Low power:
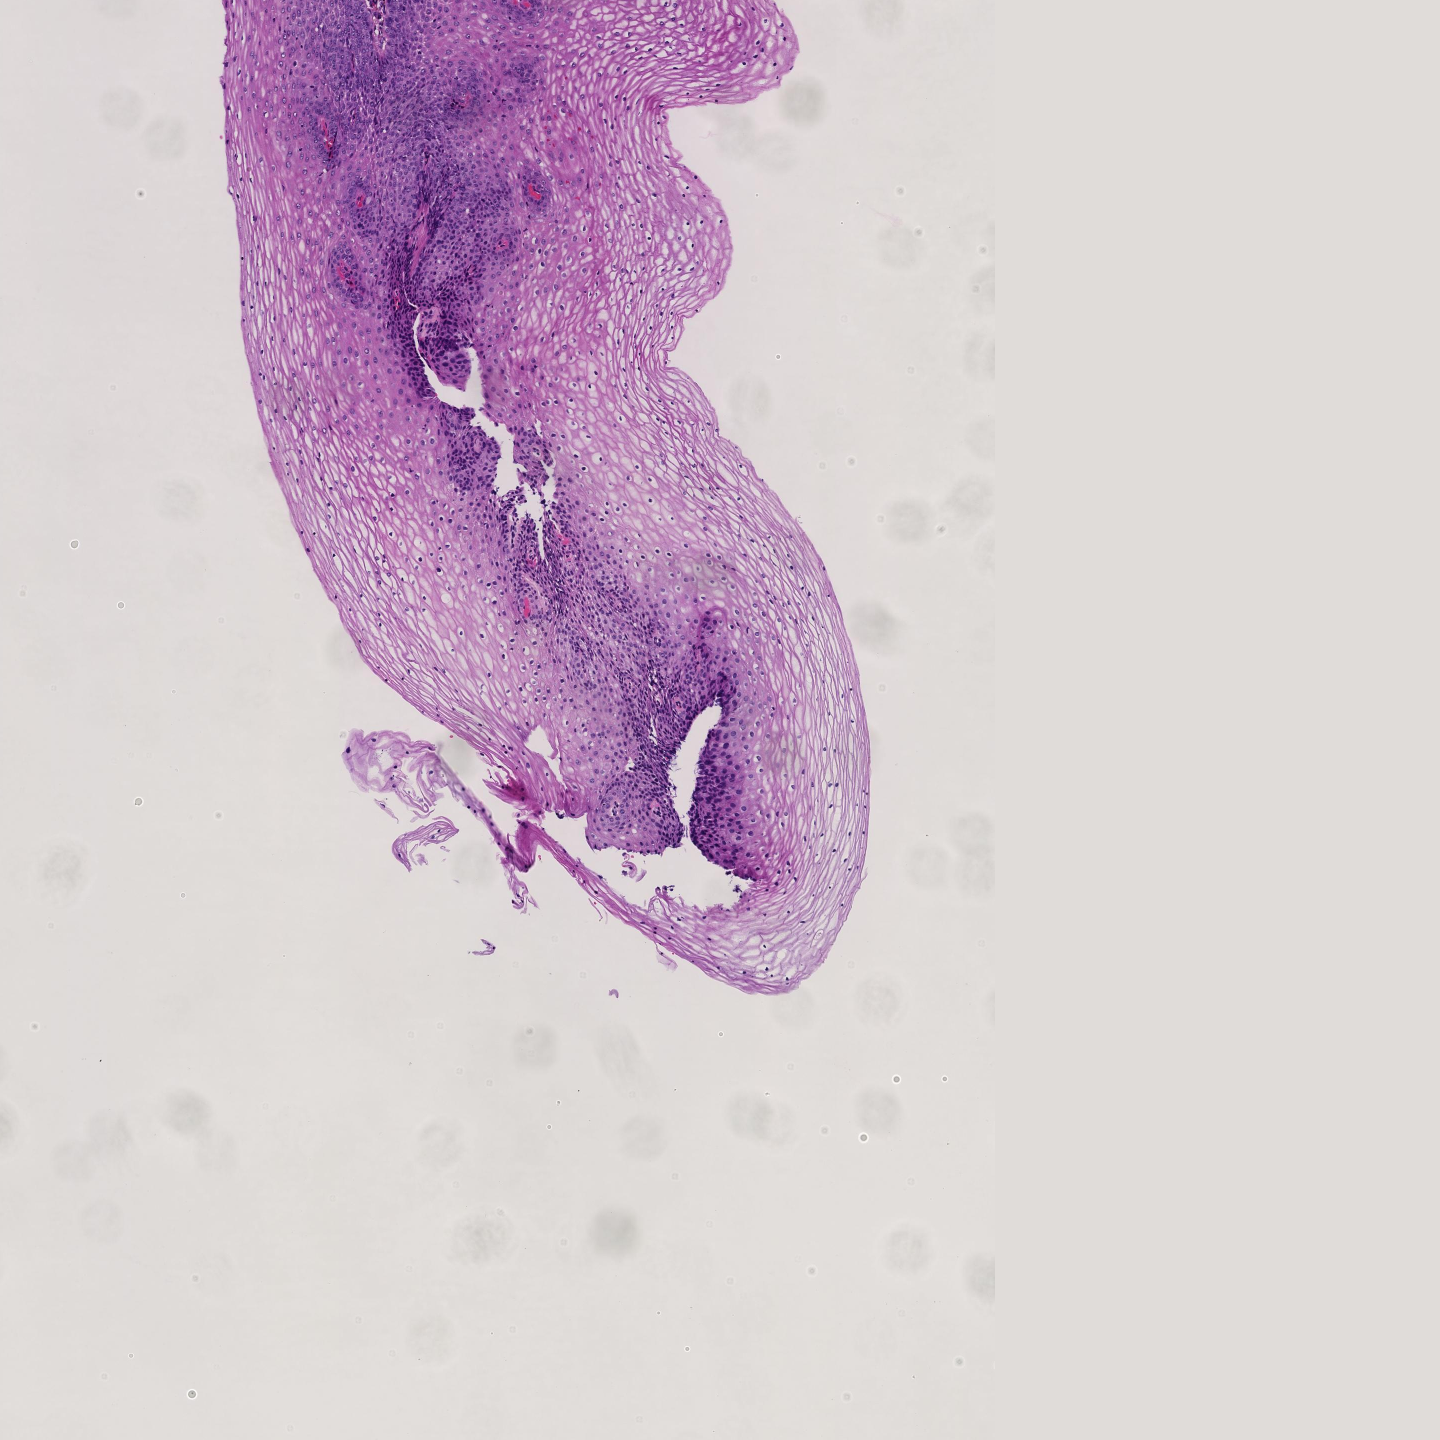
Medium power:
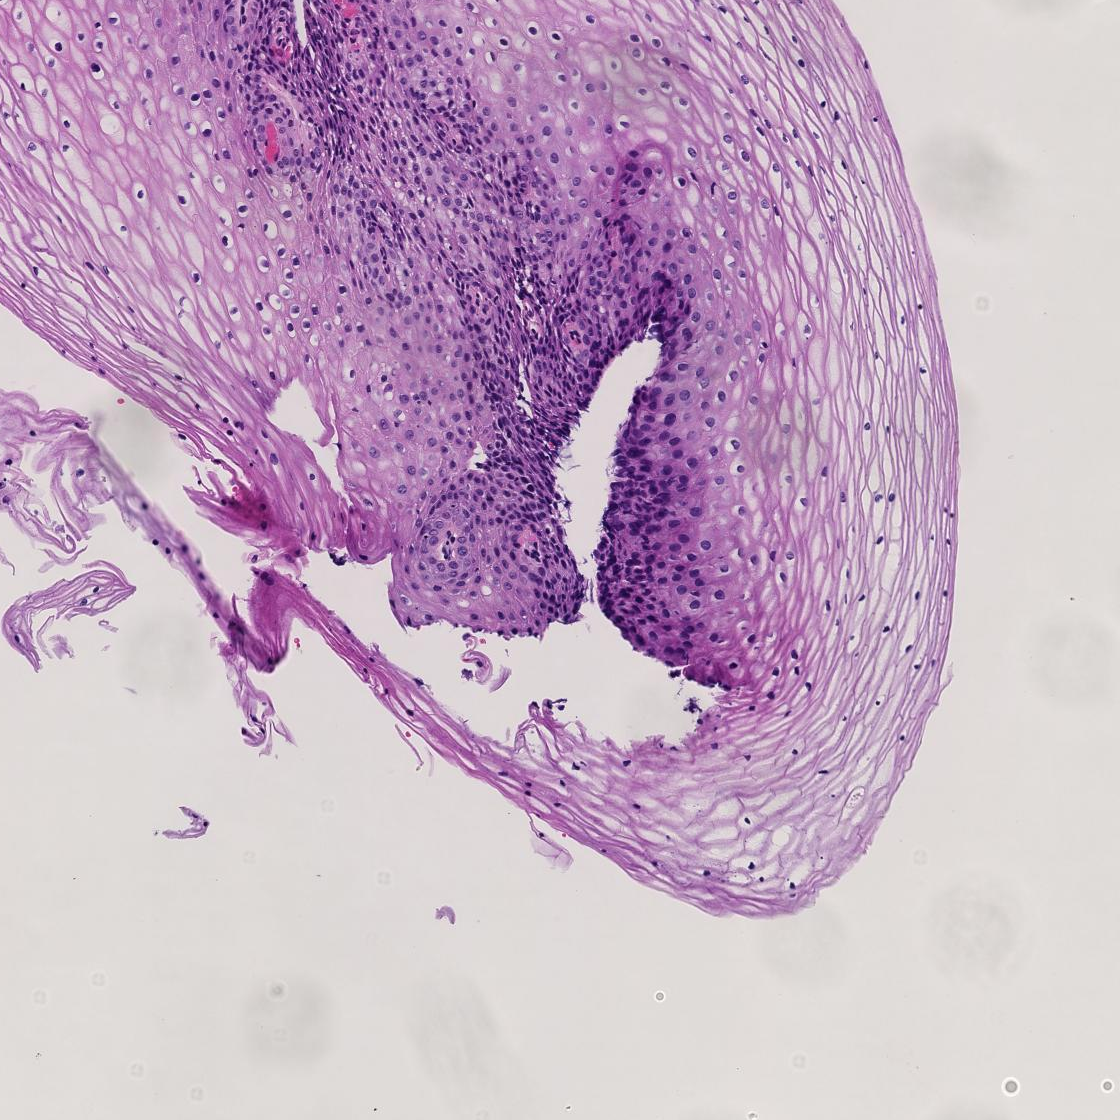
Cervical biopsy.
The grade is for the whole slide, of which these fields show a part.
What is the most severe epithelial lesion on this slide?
Most severe finding on the slide: benign (normal or subnormal).